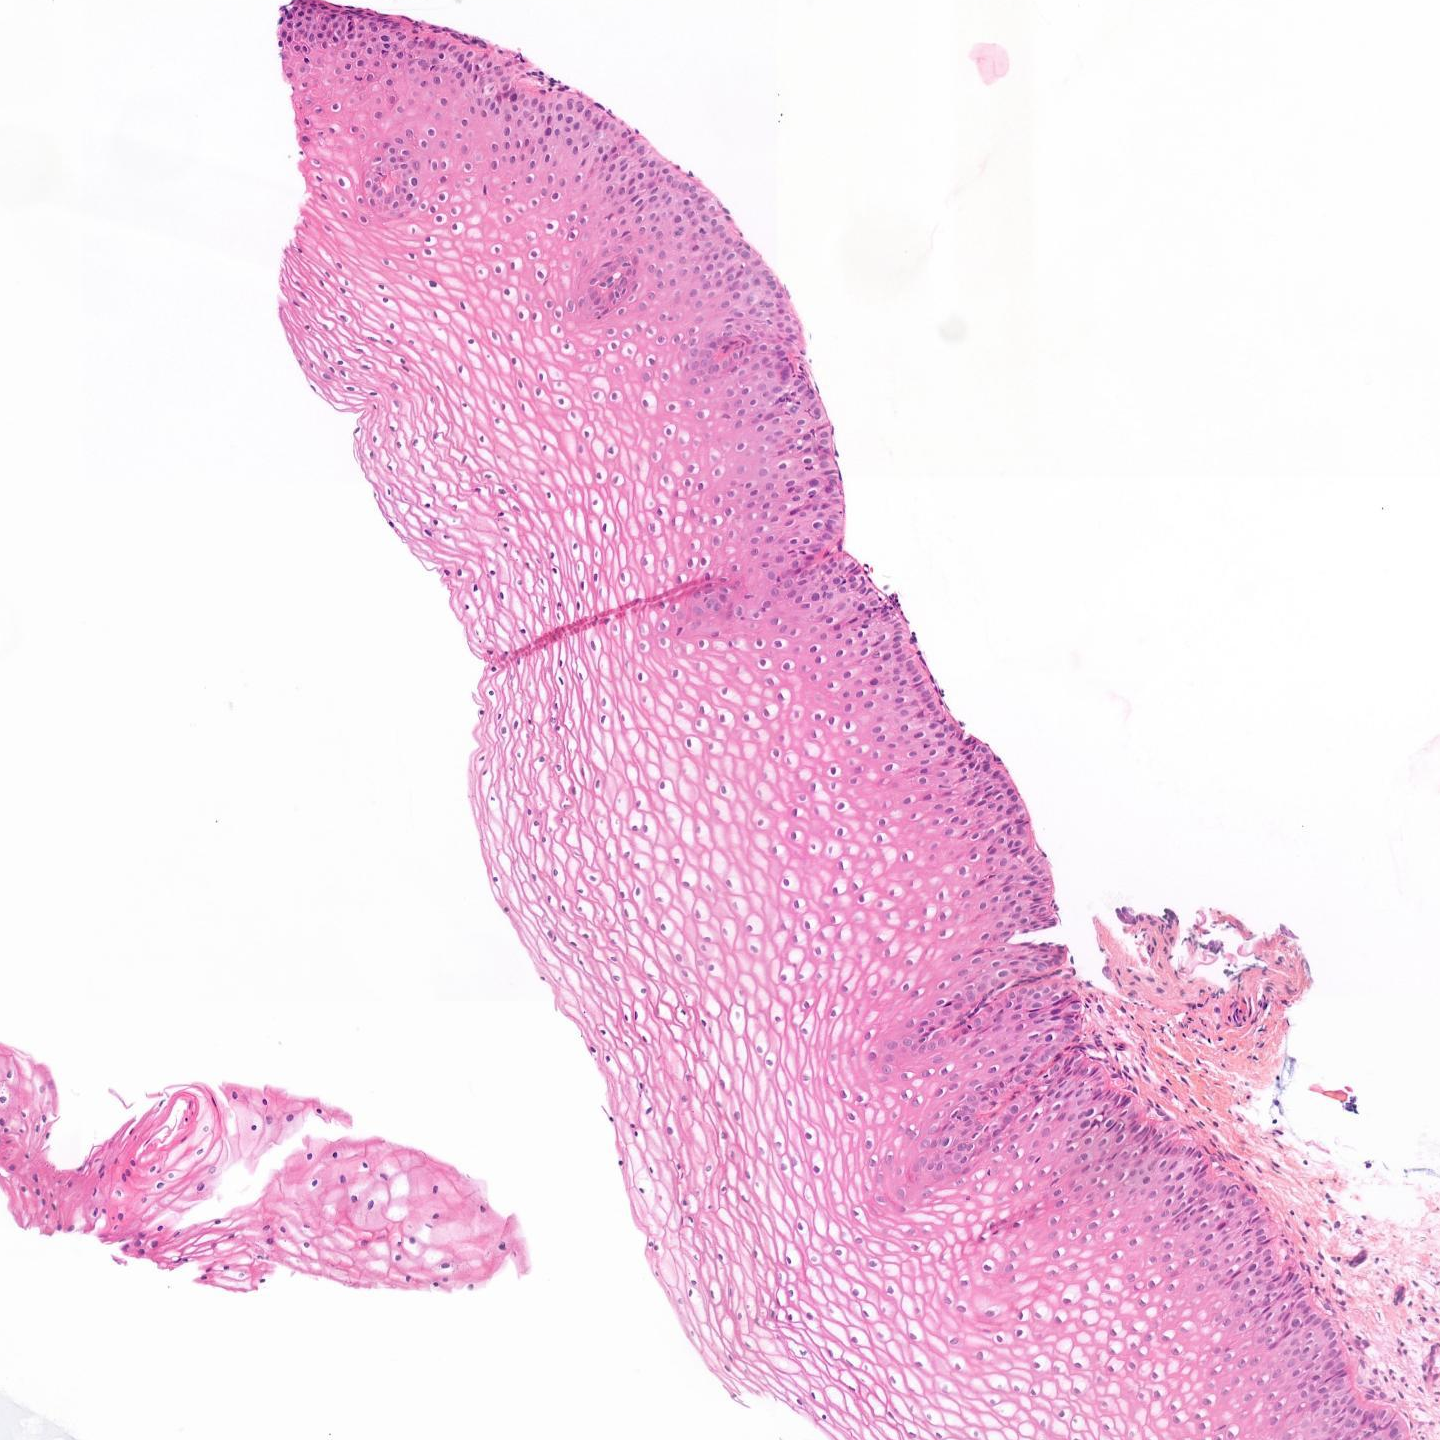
Biopsy of the uterine cervix.
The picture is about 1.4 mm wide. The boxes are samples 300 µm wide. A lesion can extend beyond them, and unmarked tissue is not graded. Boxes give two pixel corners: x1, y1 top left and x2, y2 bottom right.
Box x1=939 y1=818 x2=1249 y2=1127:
Benign.
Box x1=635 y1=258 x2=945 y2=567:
Benign.